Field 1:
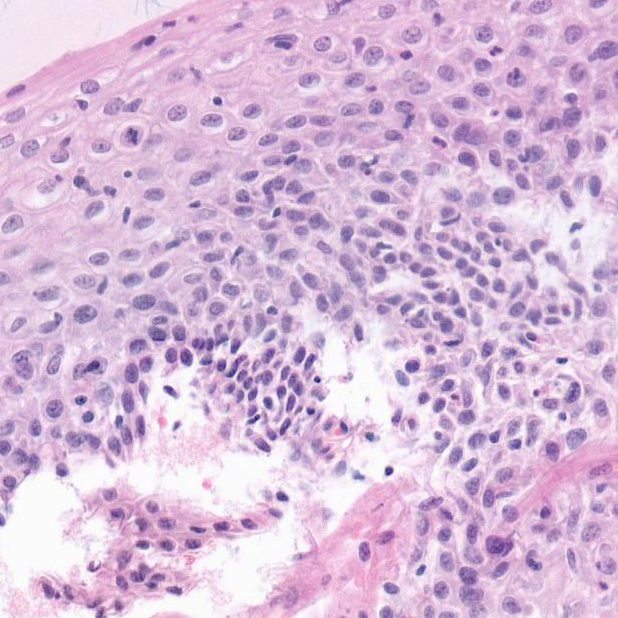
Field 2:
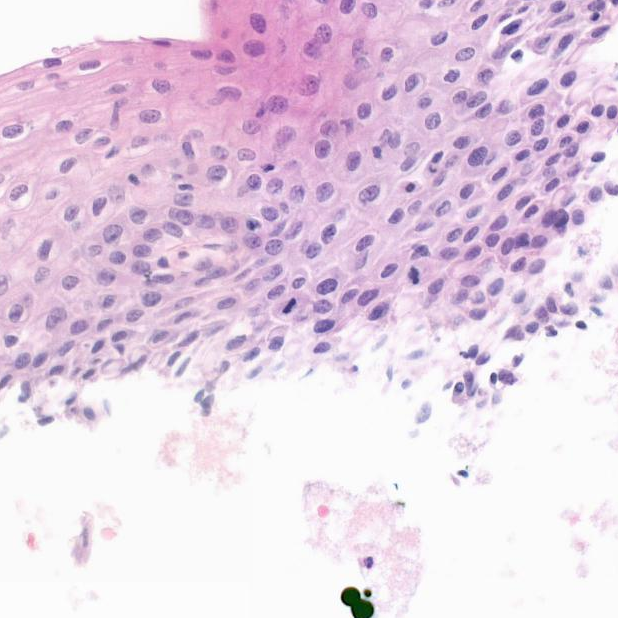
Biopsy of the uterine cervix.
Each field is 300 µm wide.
Field 1: benign (normal or subnormal).
Field 2: benign (normal or subnormal).